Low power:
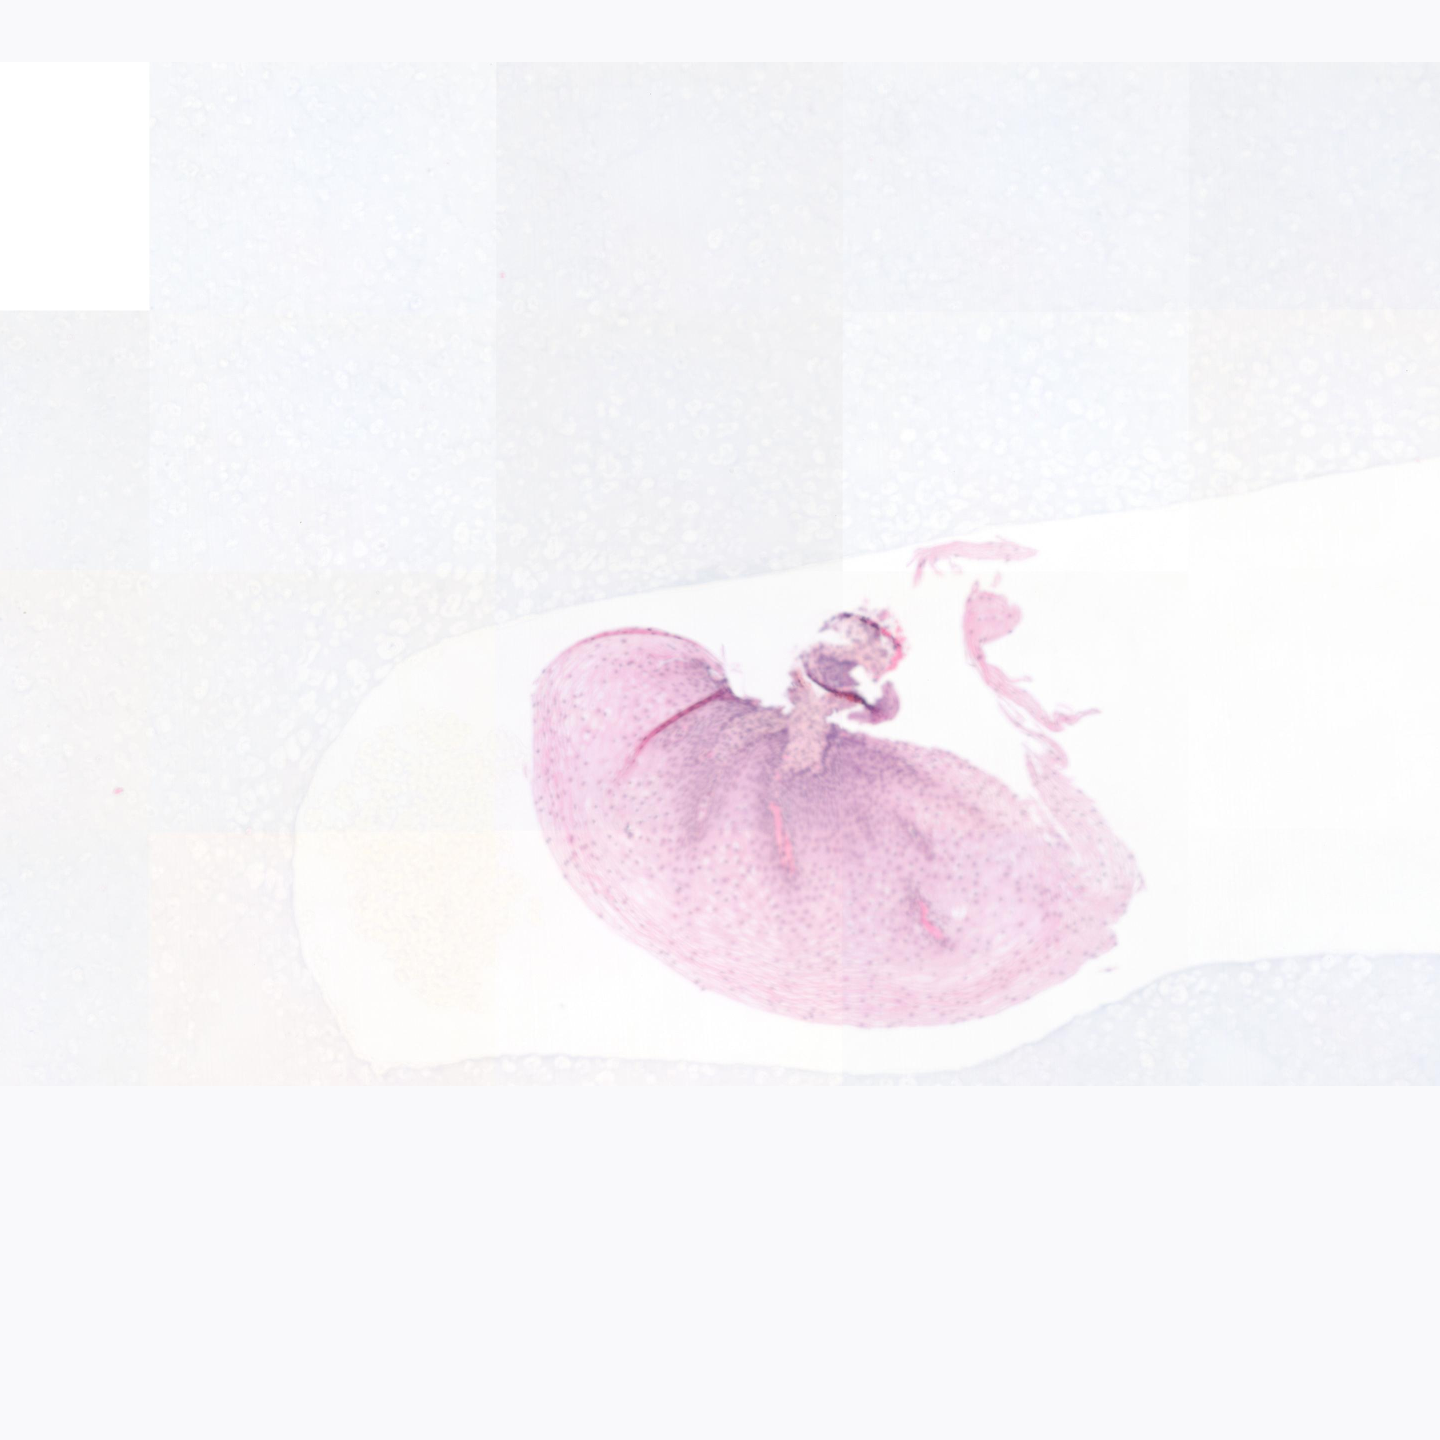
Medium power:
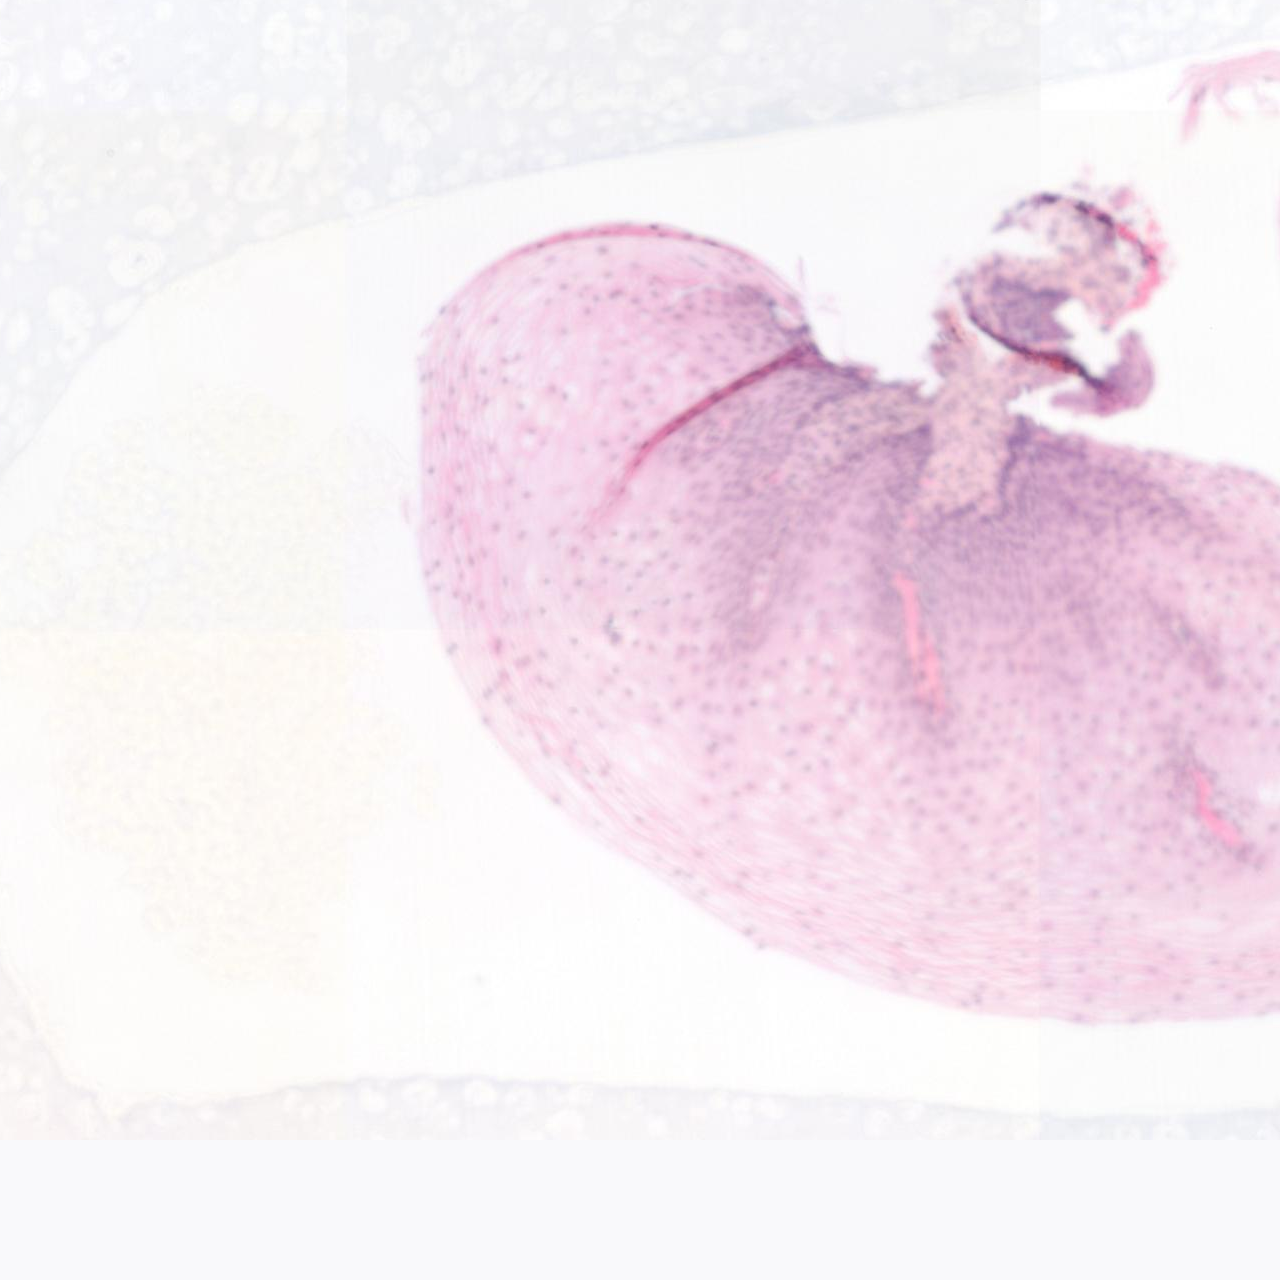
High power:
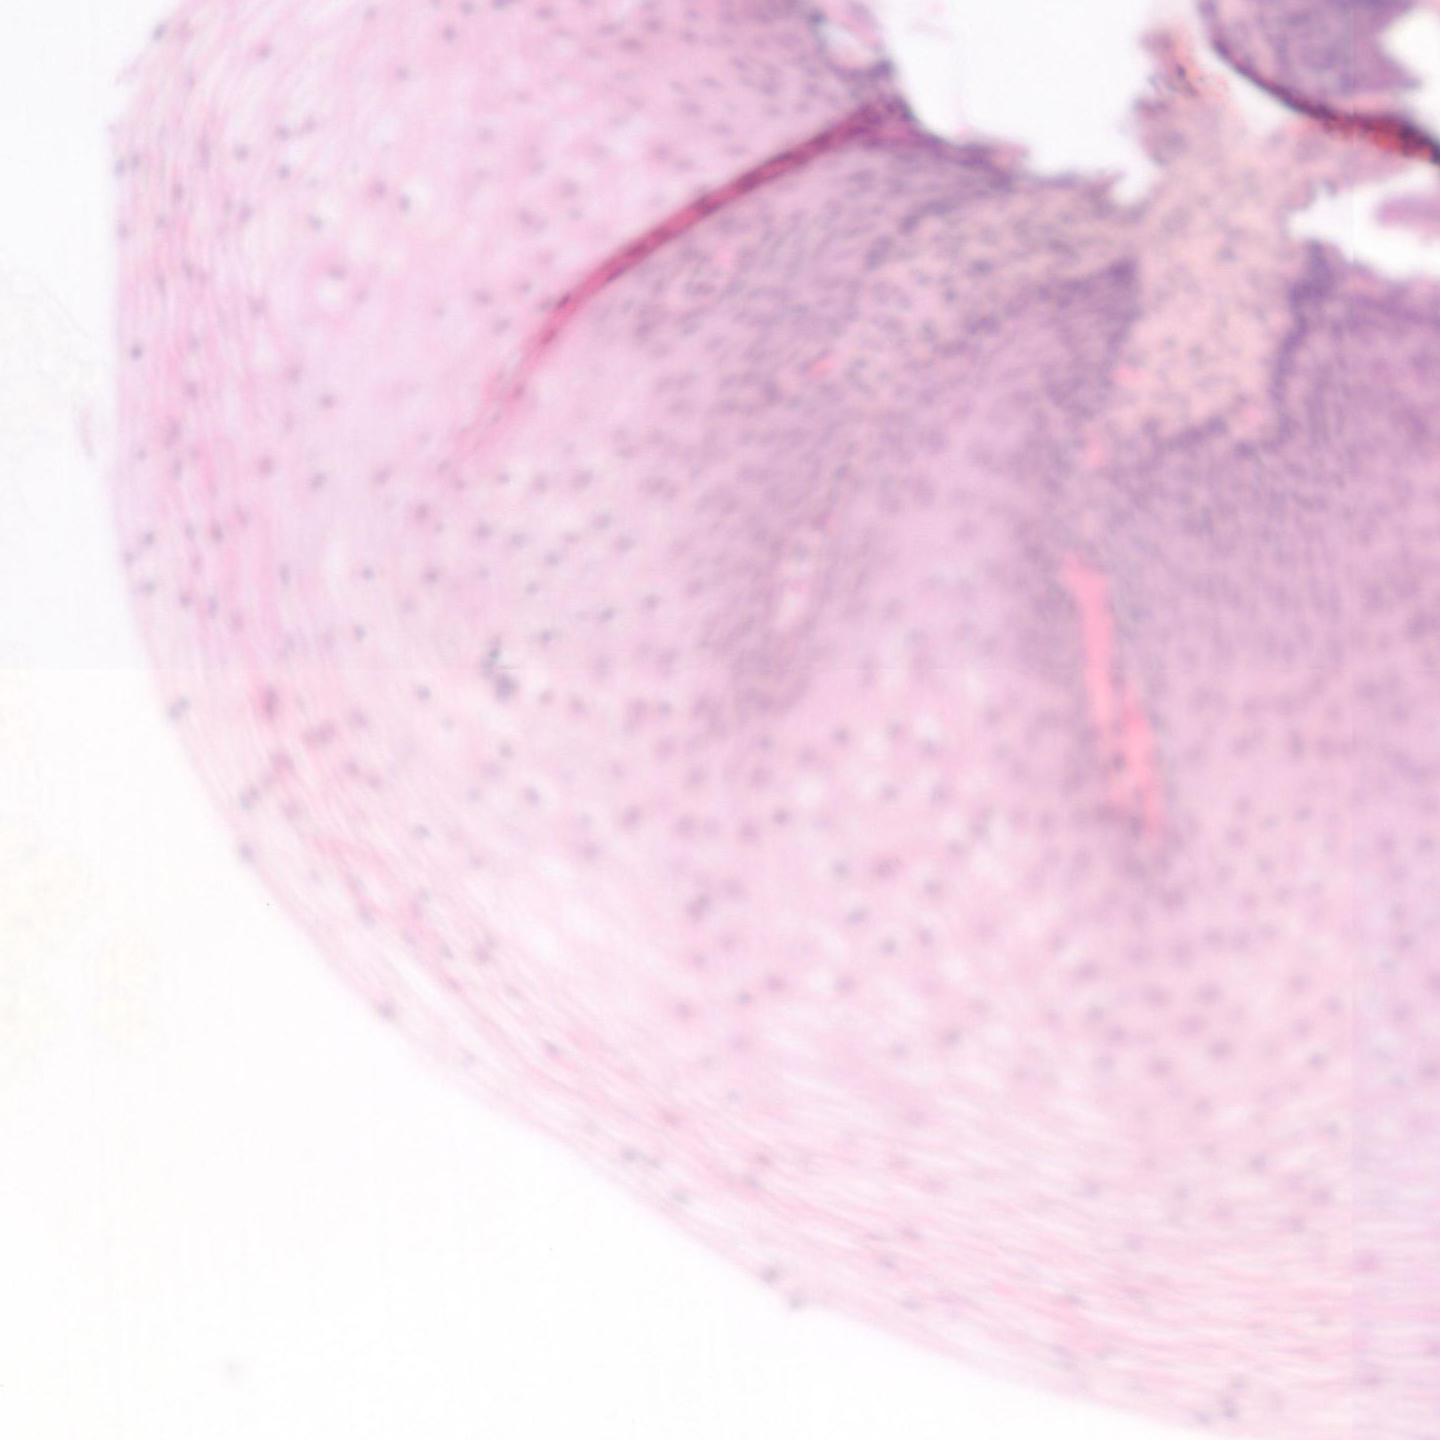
Biopsy of the uterine cervix.
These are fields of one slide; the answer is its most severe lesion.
Most severe finding on the slide: benign.